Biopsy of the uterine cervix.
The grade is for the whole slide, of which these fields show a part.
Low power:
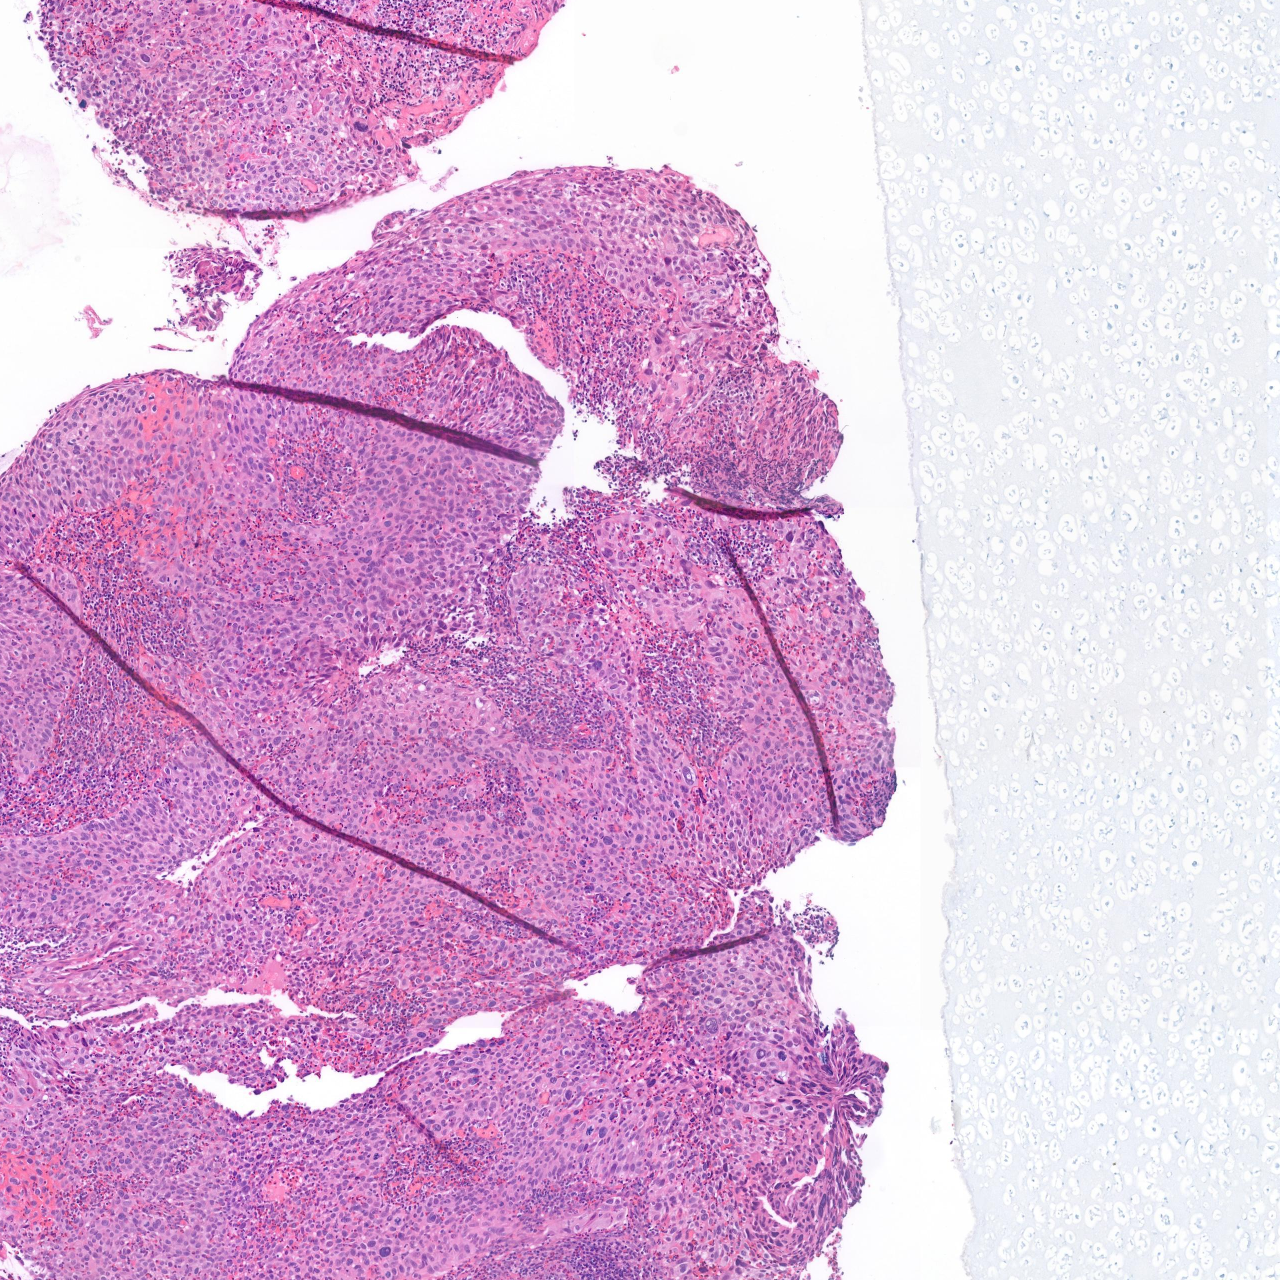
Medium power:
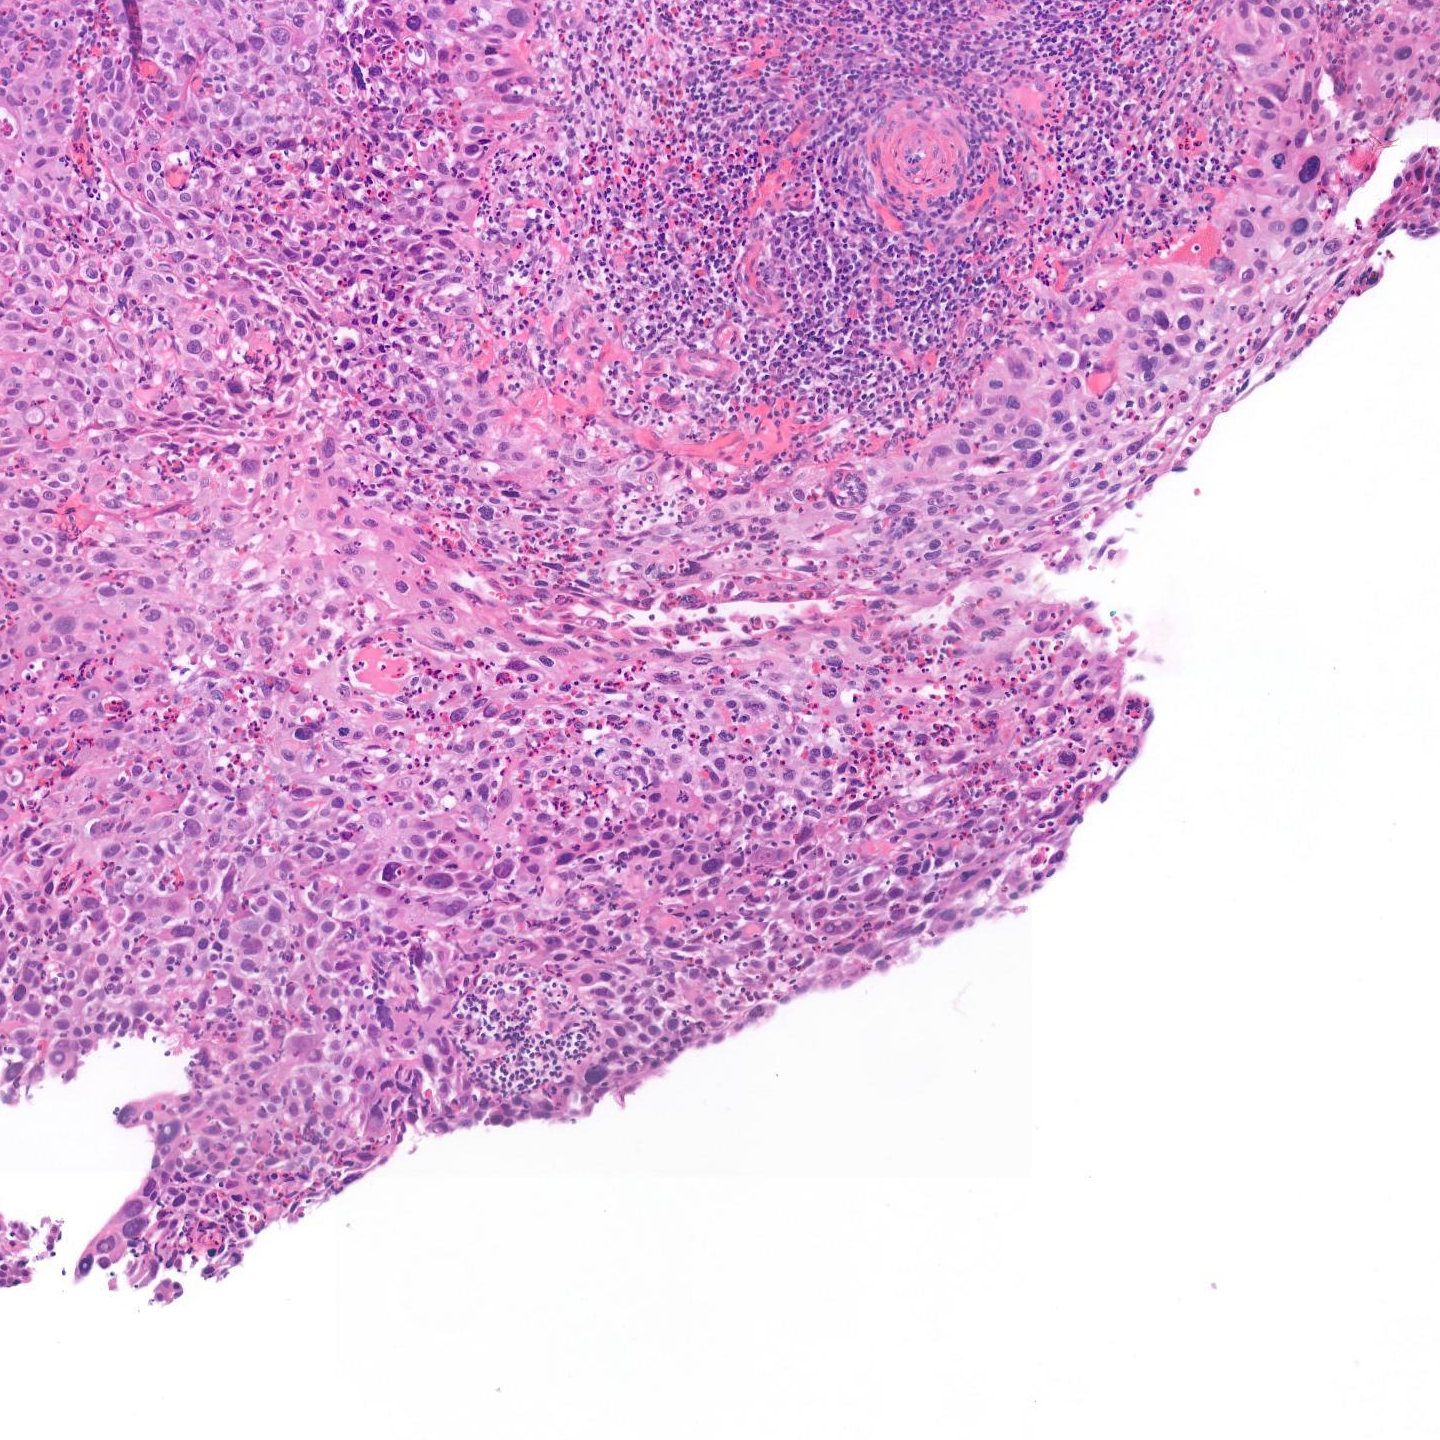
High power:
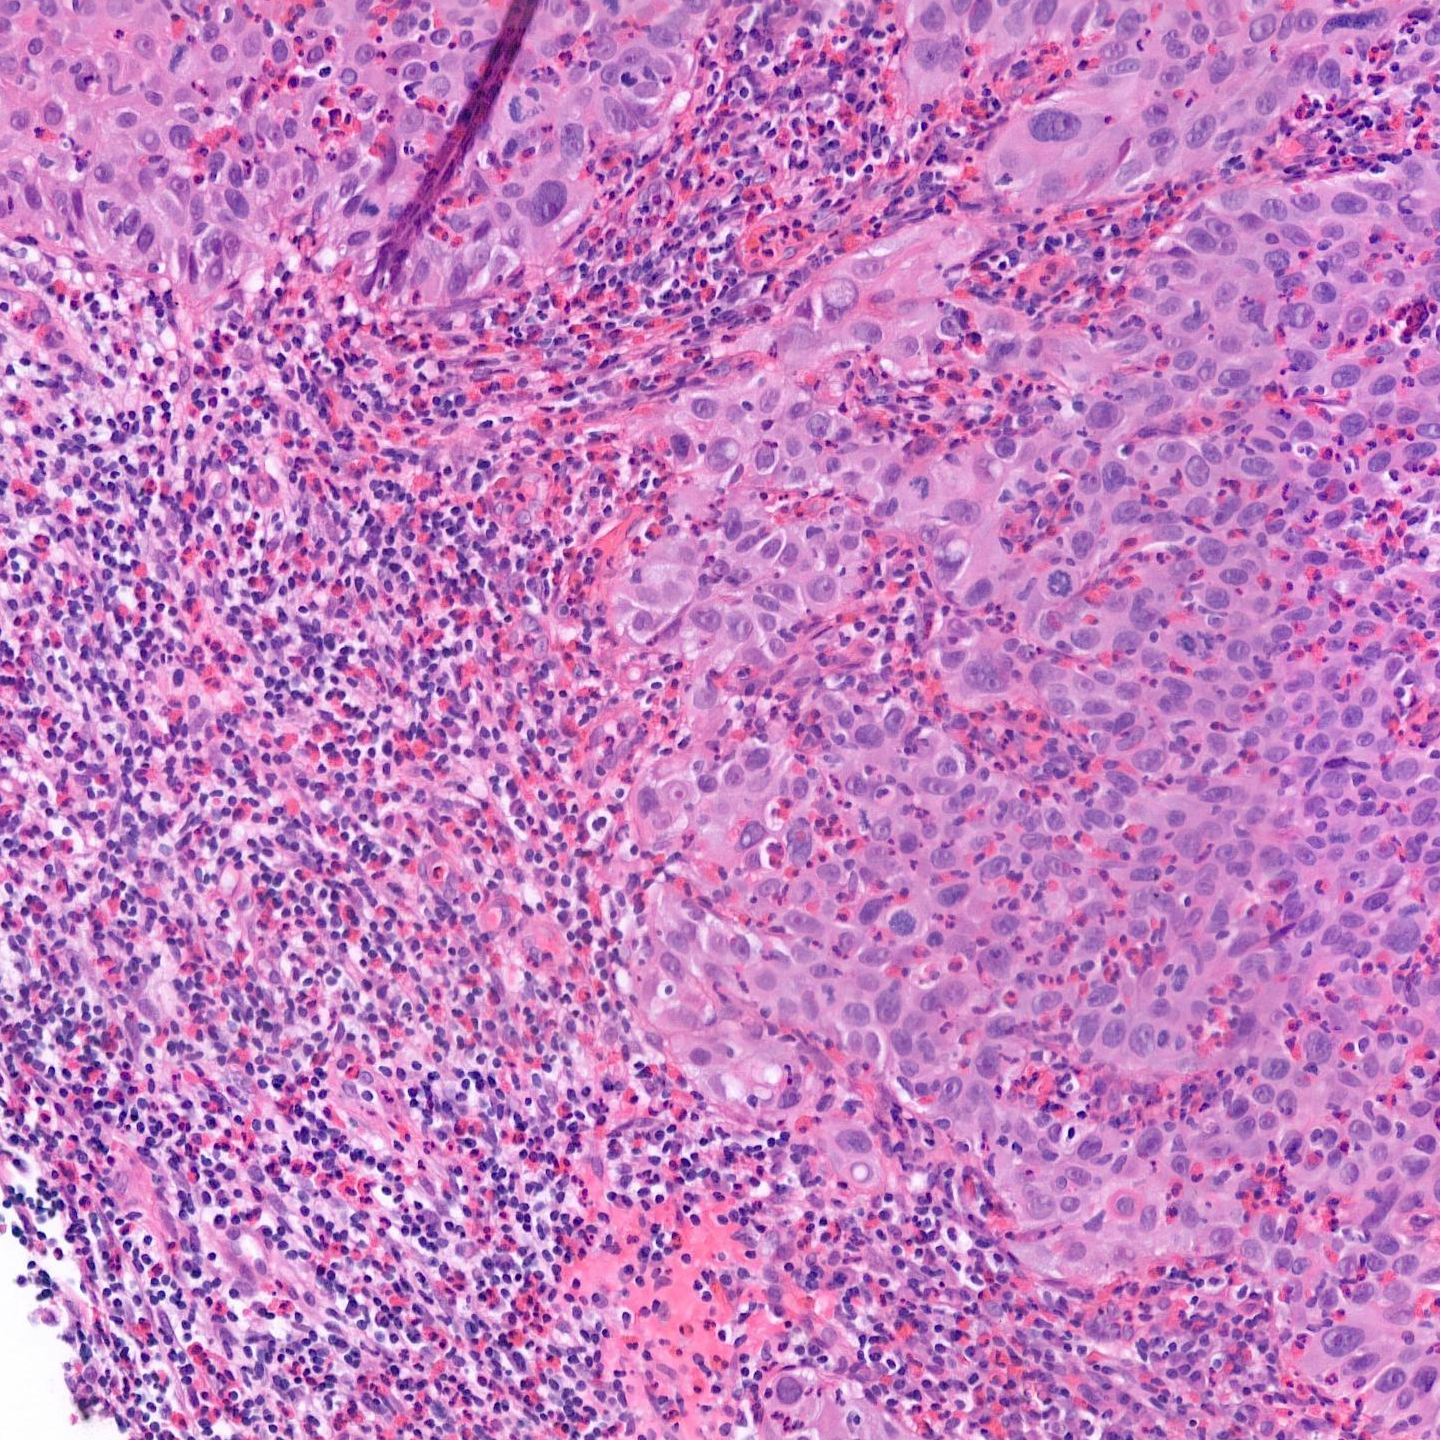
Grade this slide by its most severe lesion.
Invasive cancer (squamous carcinoma).